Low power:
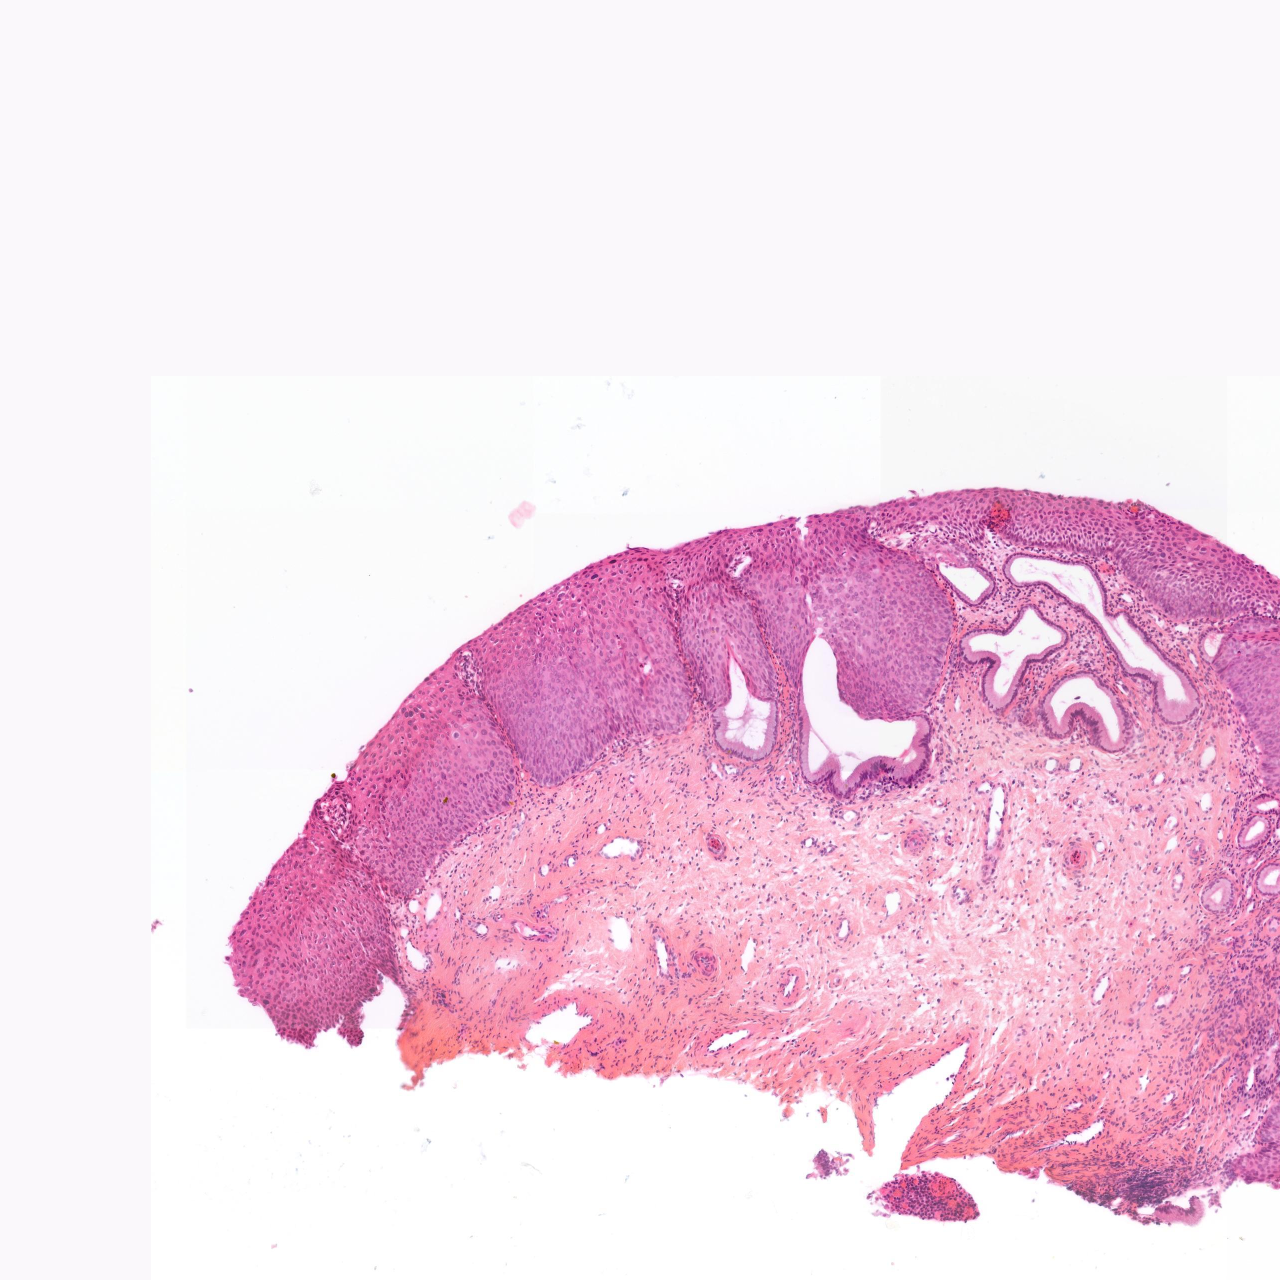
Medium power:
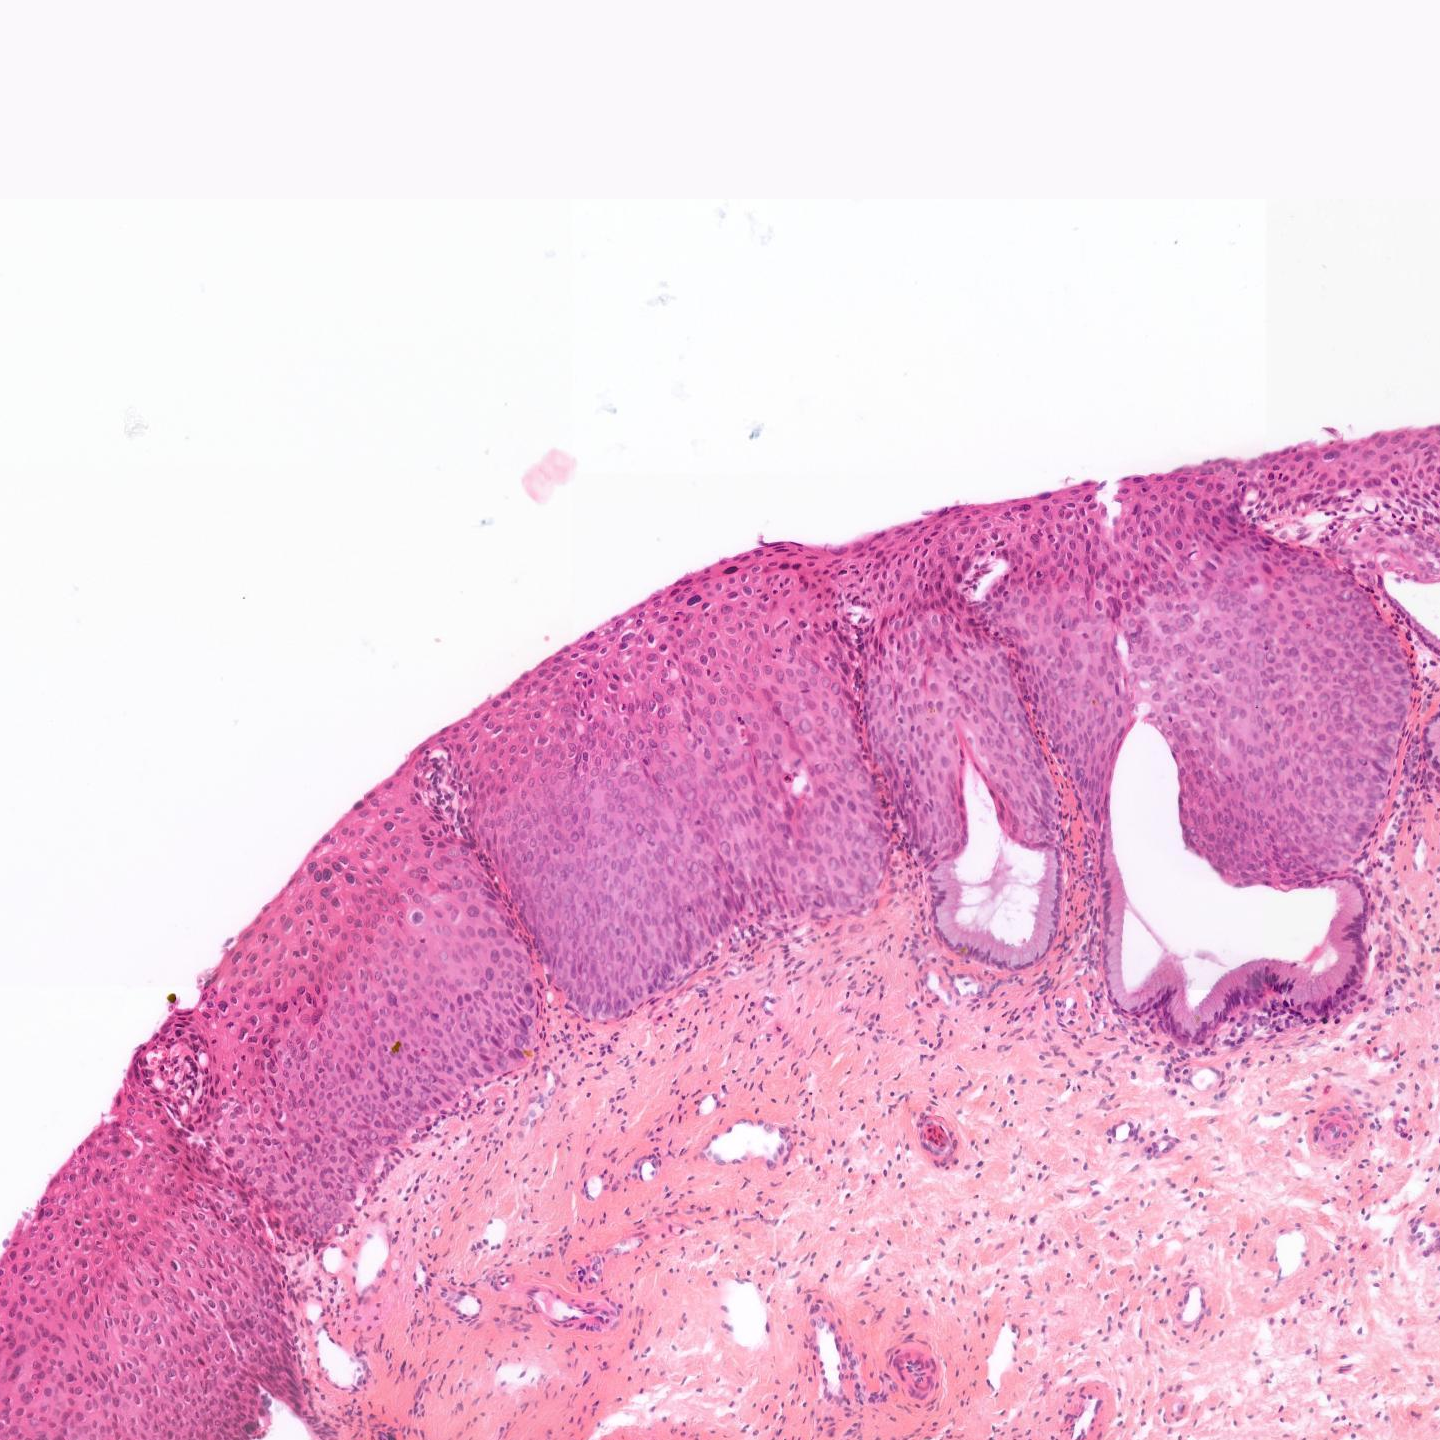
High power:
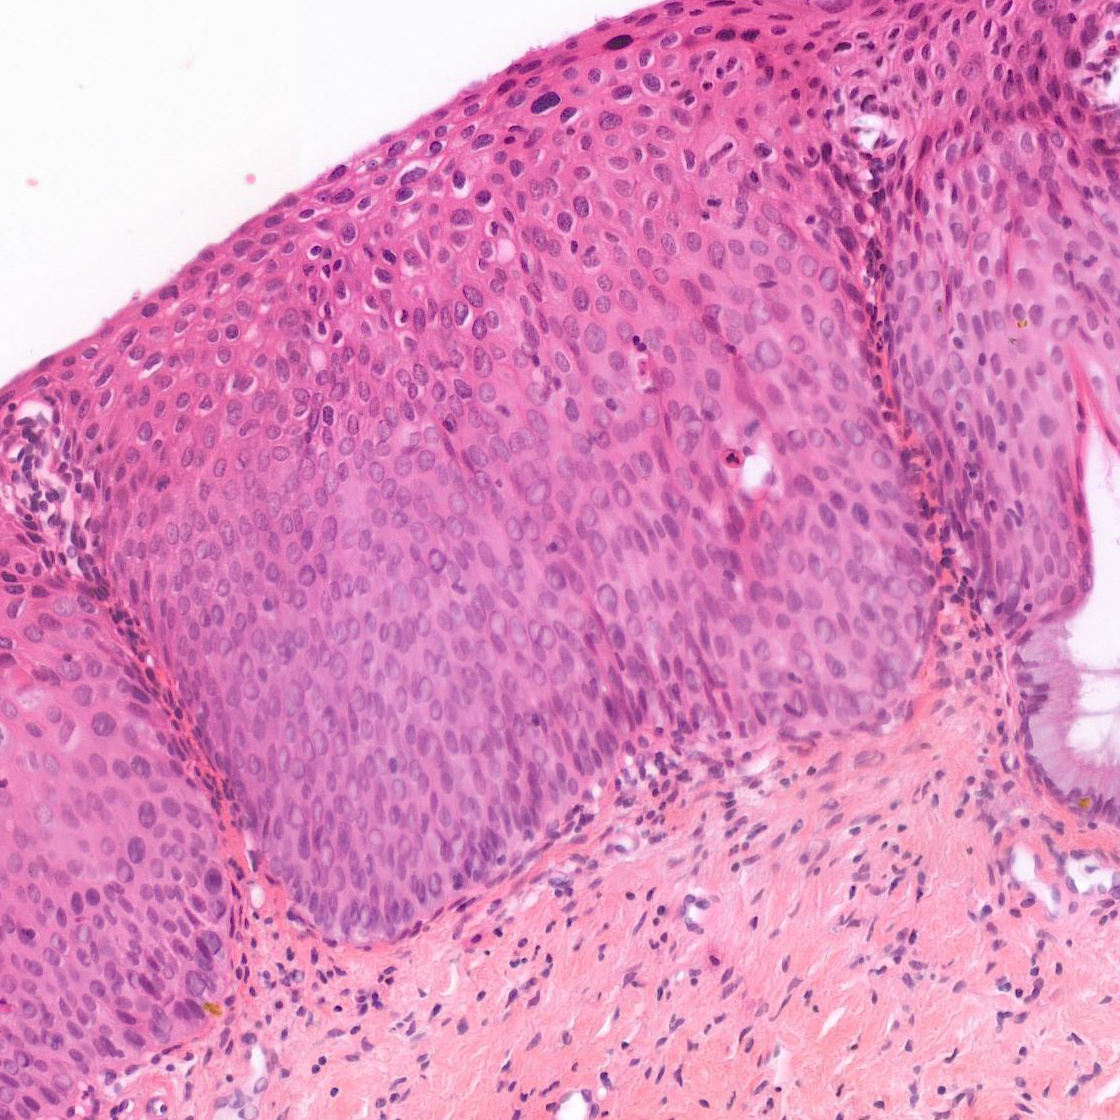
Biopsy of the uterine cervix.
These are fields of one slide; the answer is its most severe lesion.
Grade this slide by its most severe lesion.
Most severe finding on the slide: high-grade squamous intraepithelial lesion.